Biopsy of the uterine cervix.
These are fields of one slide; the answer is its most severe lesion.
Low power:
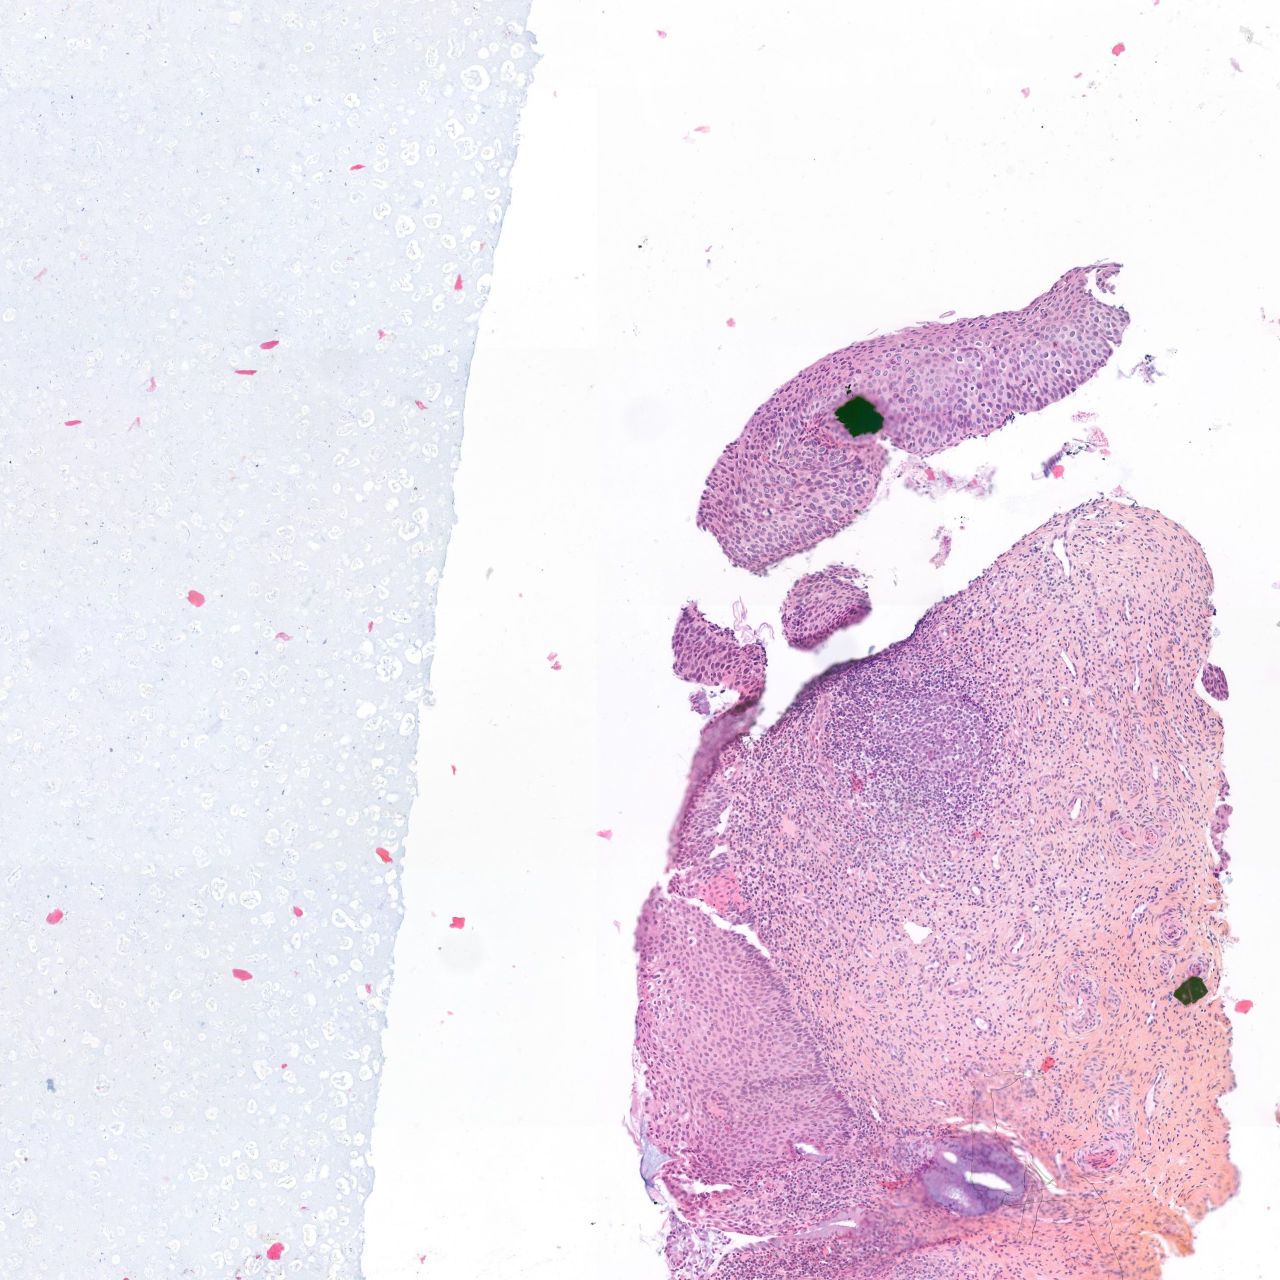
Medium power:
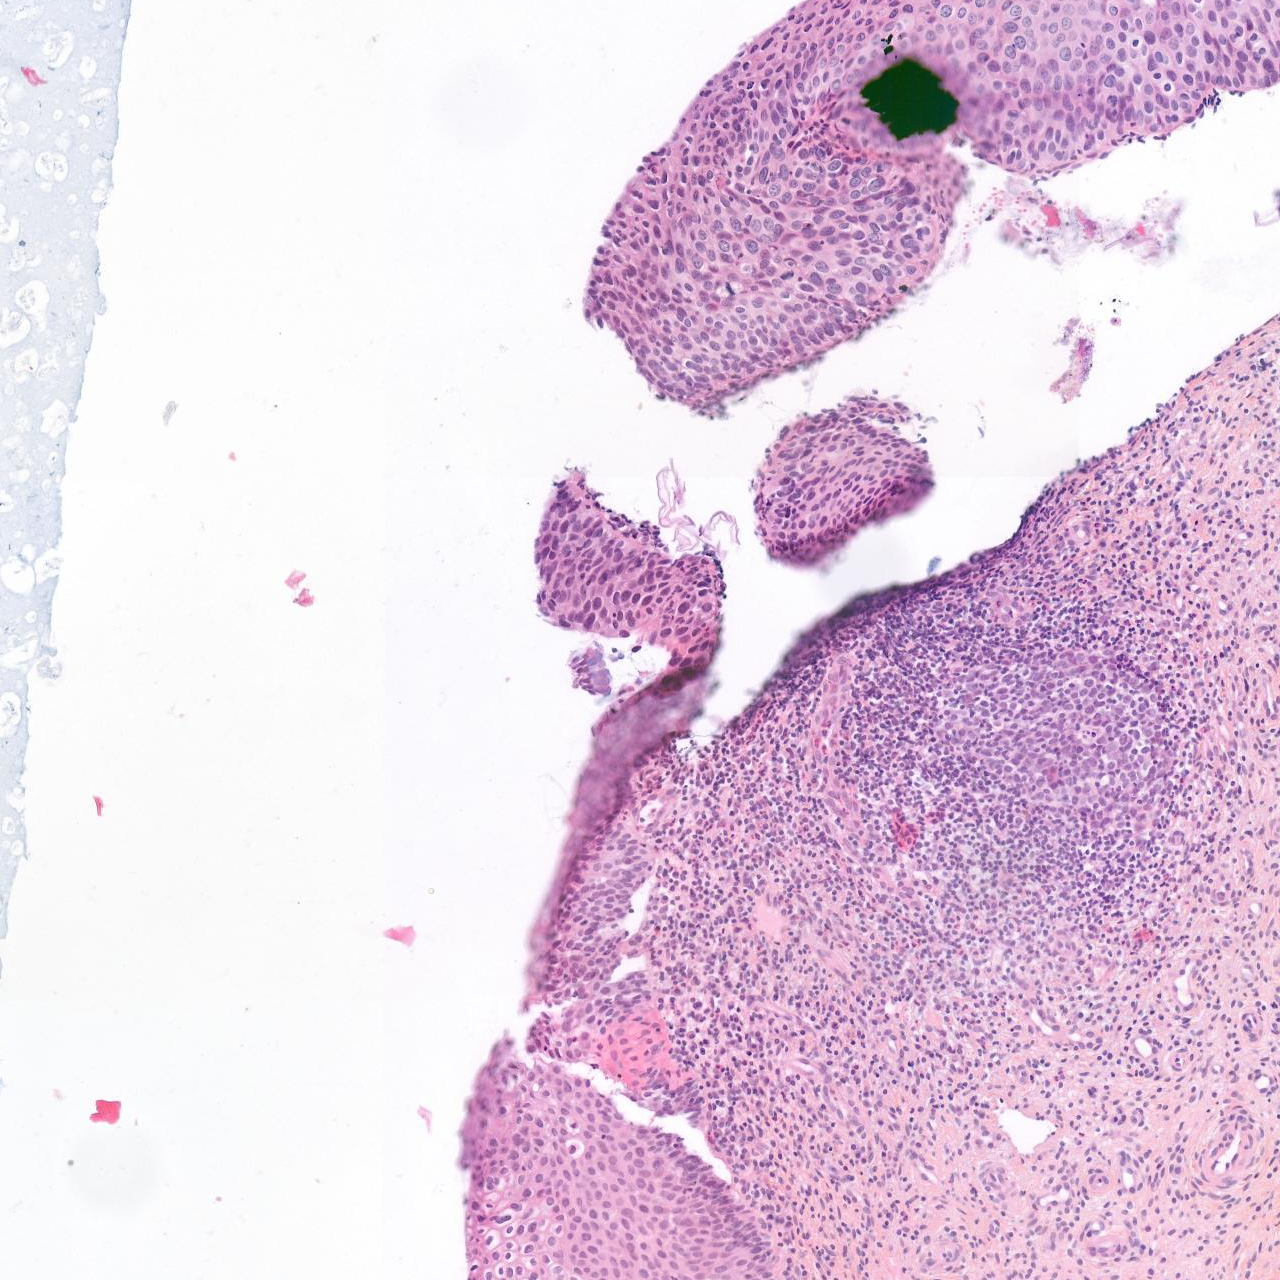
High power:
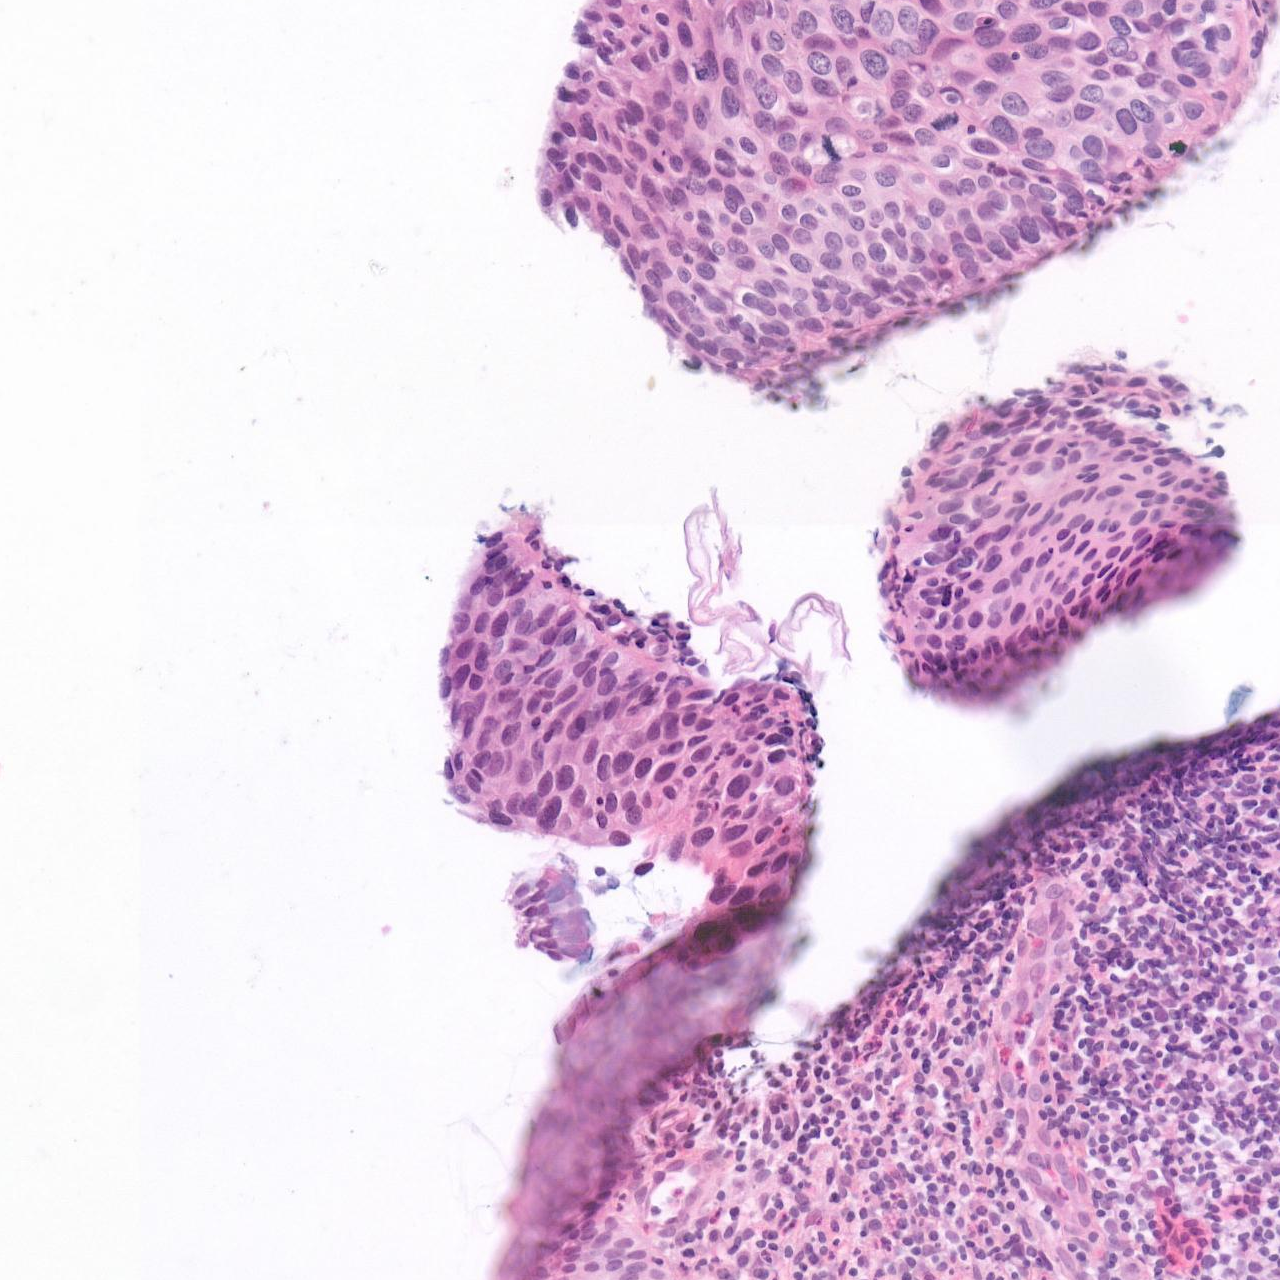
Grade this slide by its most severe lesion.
Most severe finding on the slide: HSIL (high-grade squamous intraepithelial lesion).